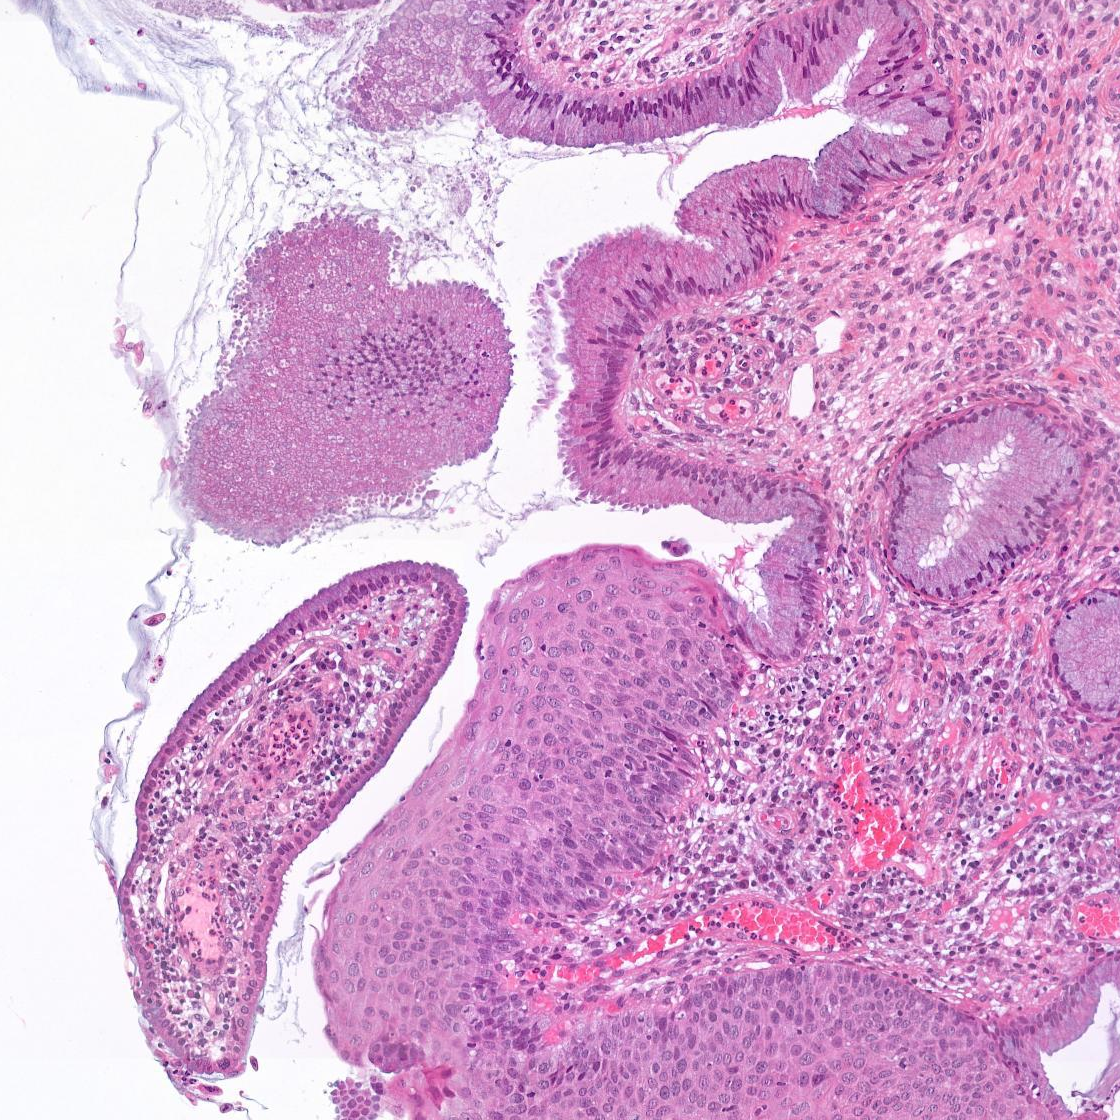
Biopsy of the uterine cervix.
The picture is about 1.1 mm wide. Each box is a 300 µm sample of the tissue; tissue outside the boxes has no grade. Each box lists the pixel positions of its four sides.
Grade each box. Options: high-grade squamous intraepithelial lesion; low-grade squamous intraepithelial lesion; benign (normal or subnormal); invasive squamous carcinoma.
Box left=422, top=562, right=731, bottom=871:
High-grade squamous intraepithelial lesion.